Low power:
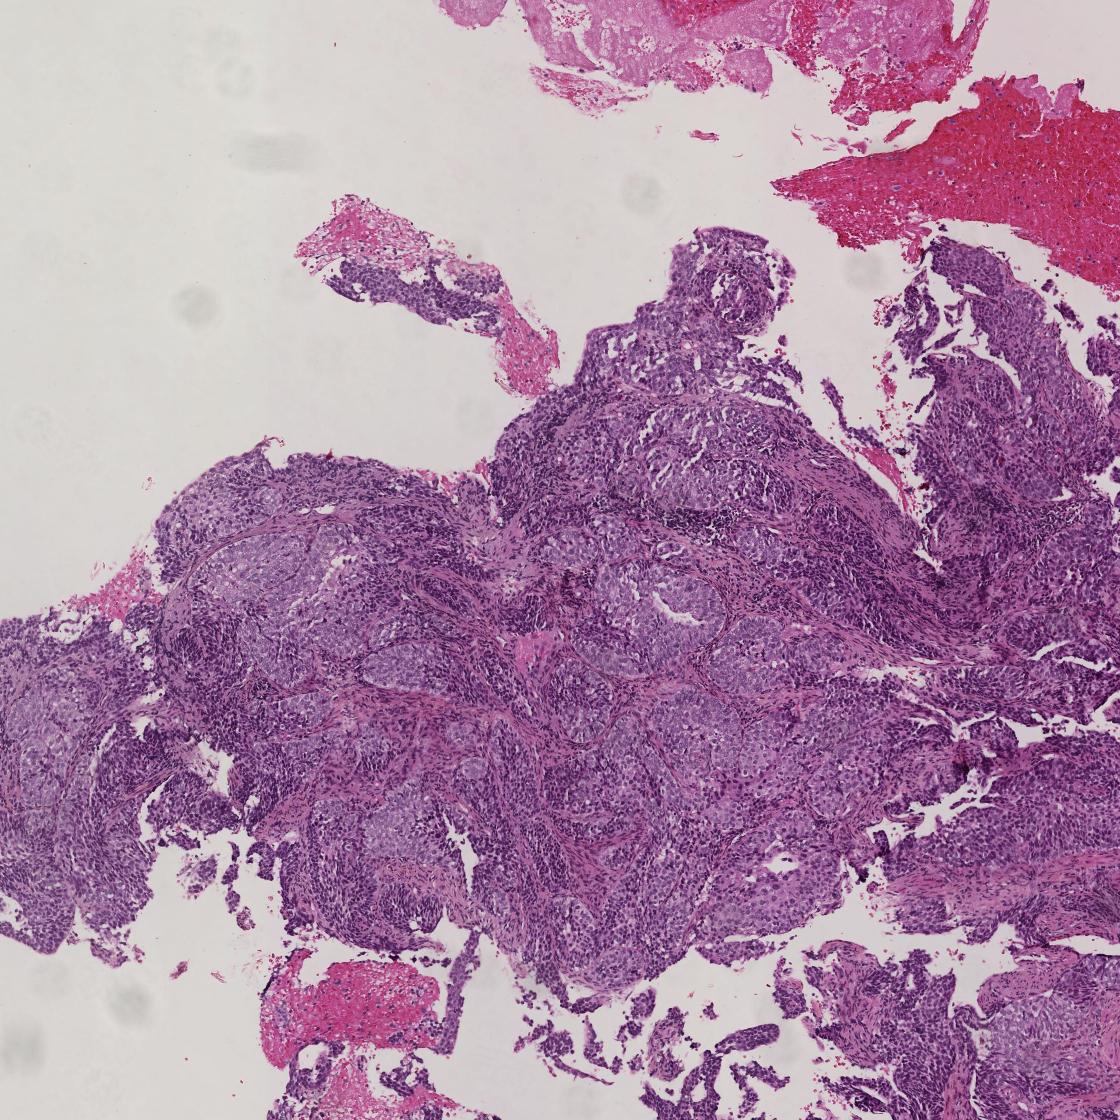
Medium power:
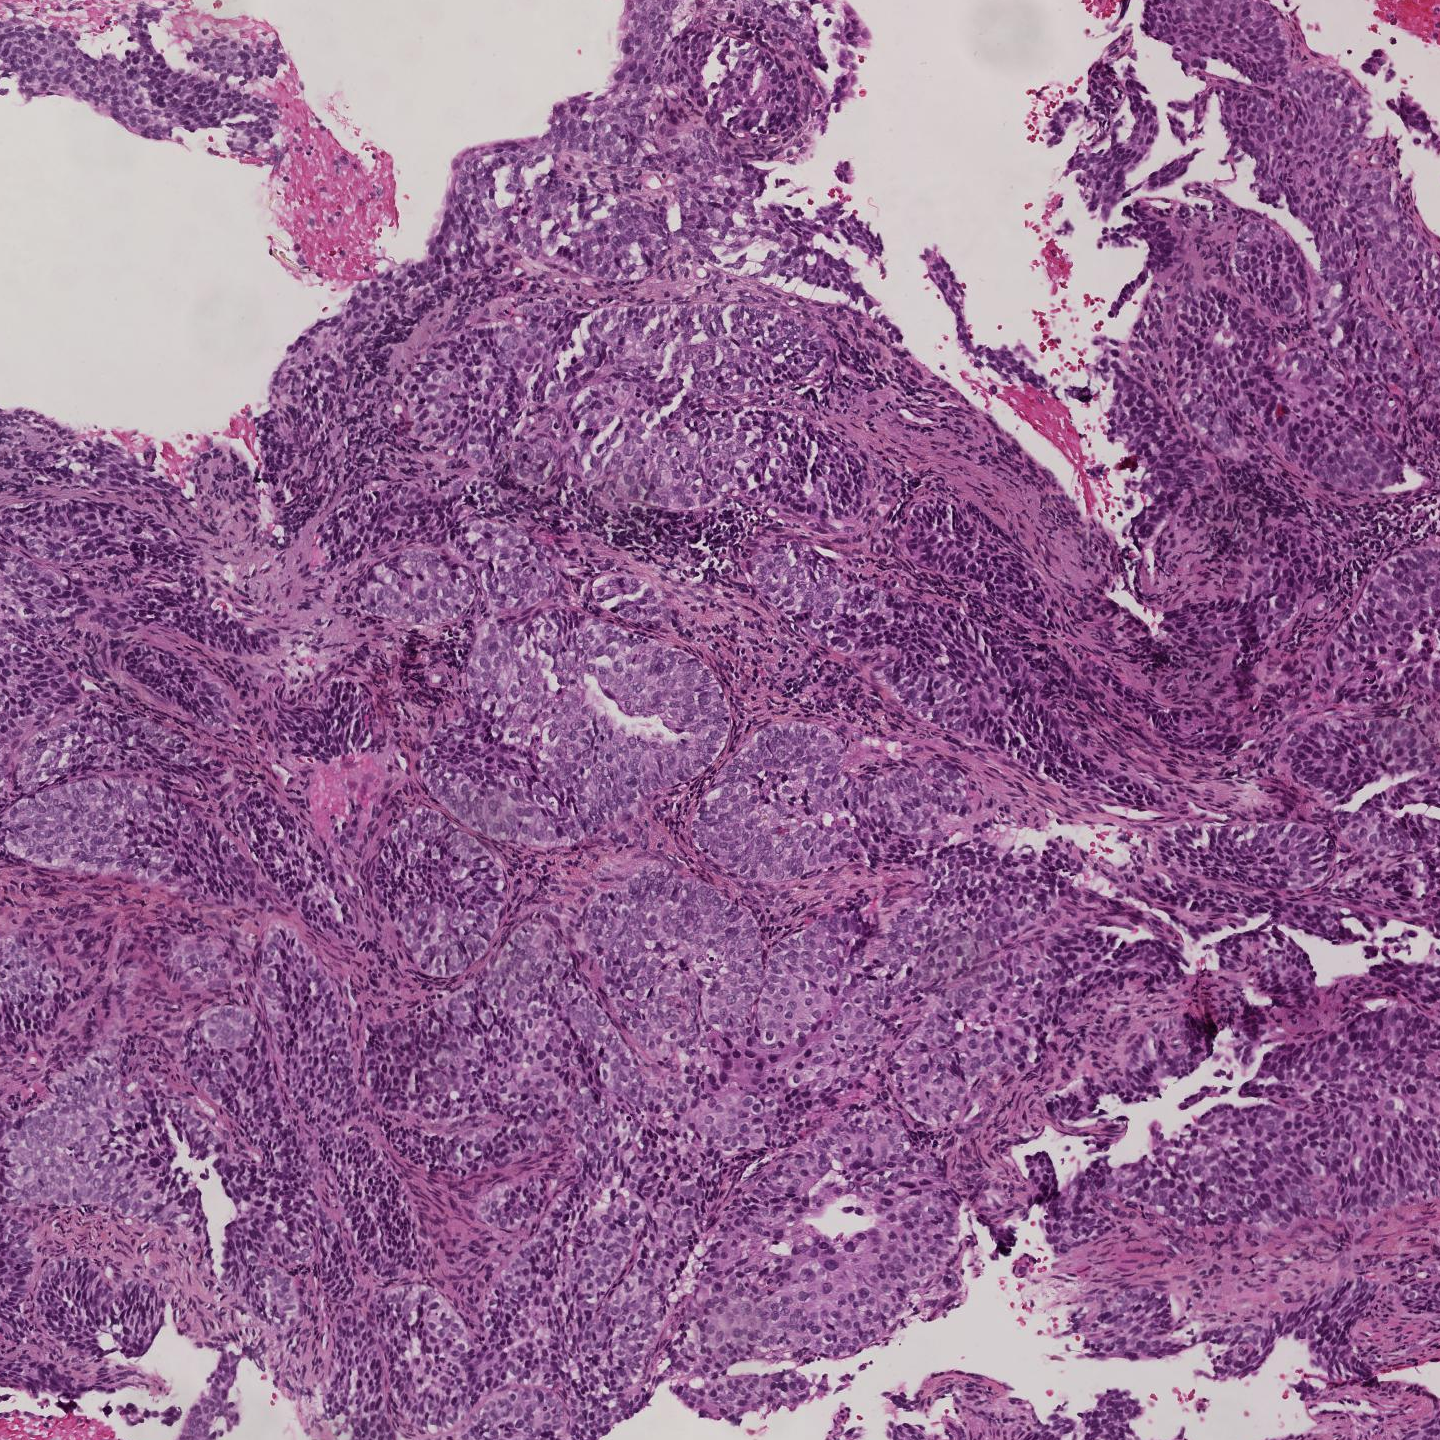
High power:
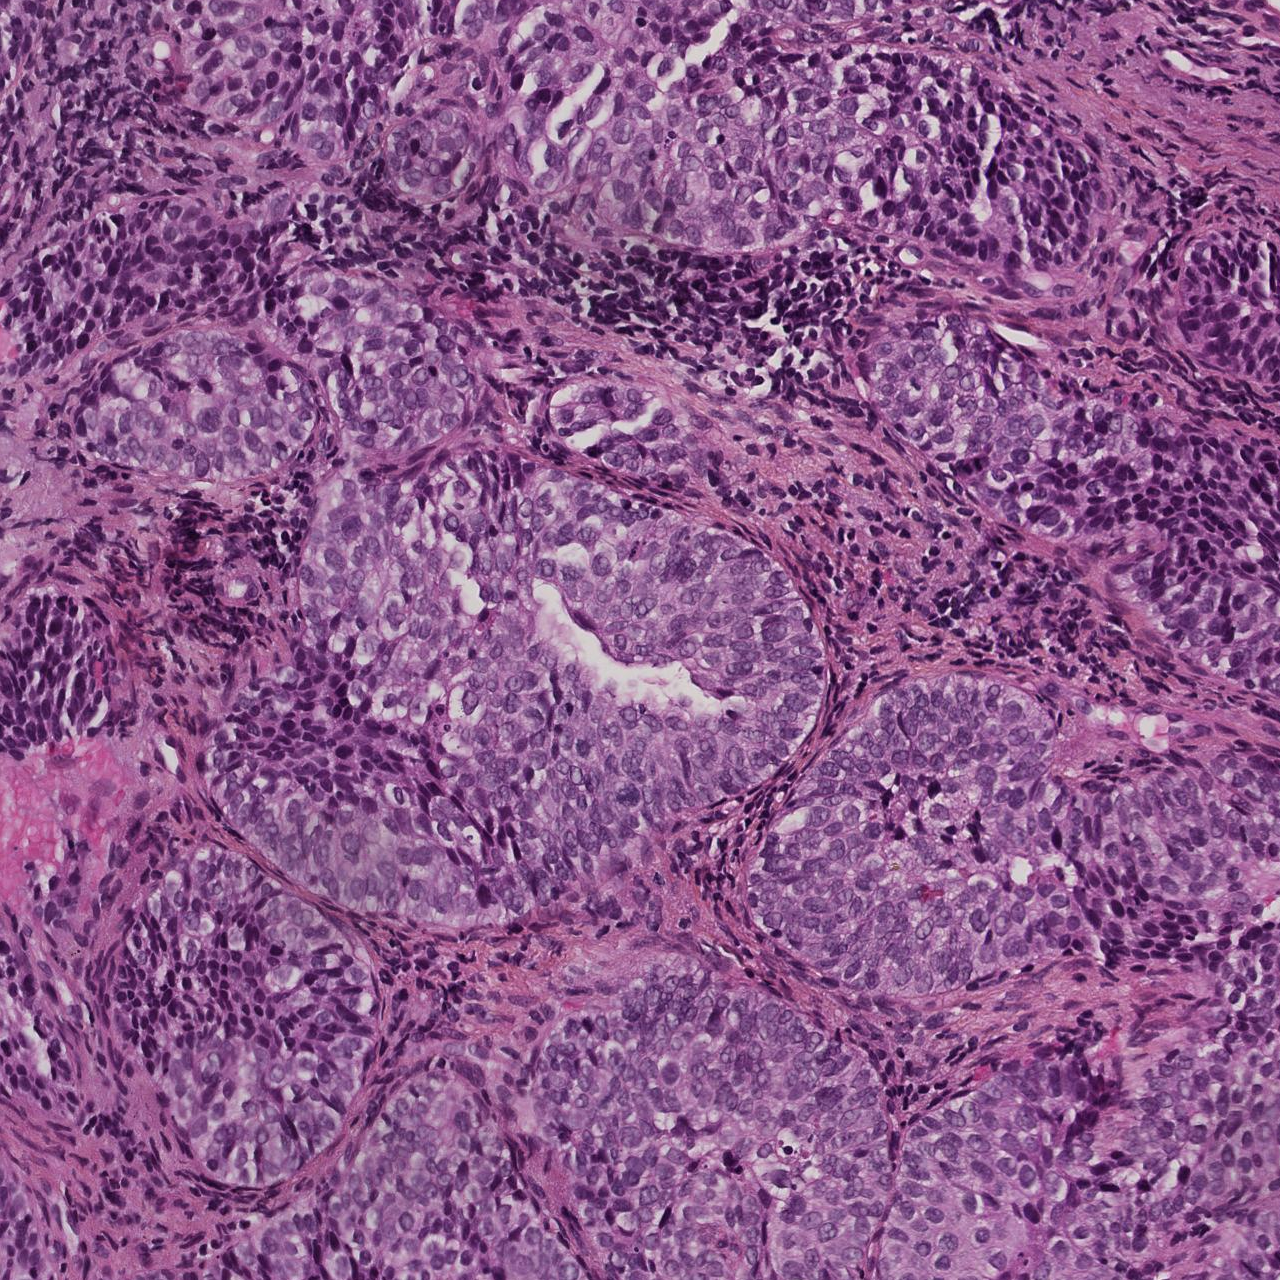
Biopsy of the uterine cervix.
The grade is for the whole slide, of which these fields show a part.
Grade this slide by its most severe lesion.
Invasive cancer (squamous carcinoma).